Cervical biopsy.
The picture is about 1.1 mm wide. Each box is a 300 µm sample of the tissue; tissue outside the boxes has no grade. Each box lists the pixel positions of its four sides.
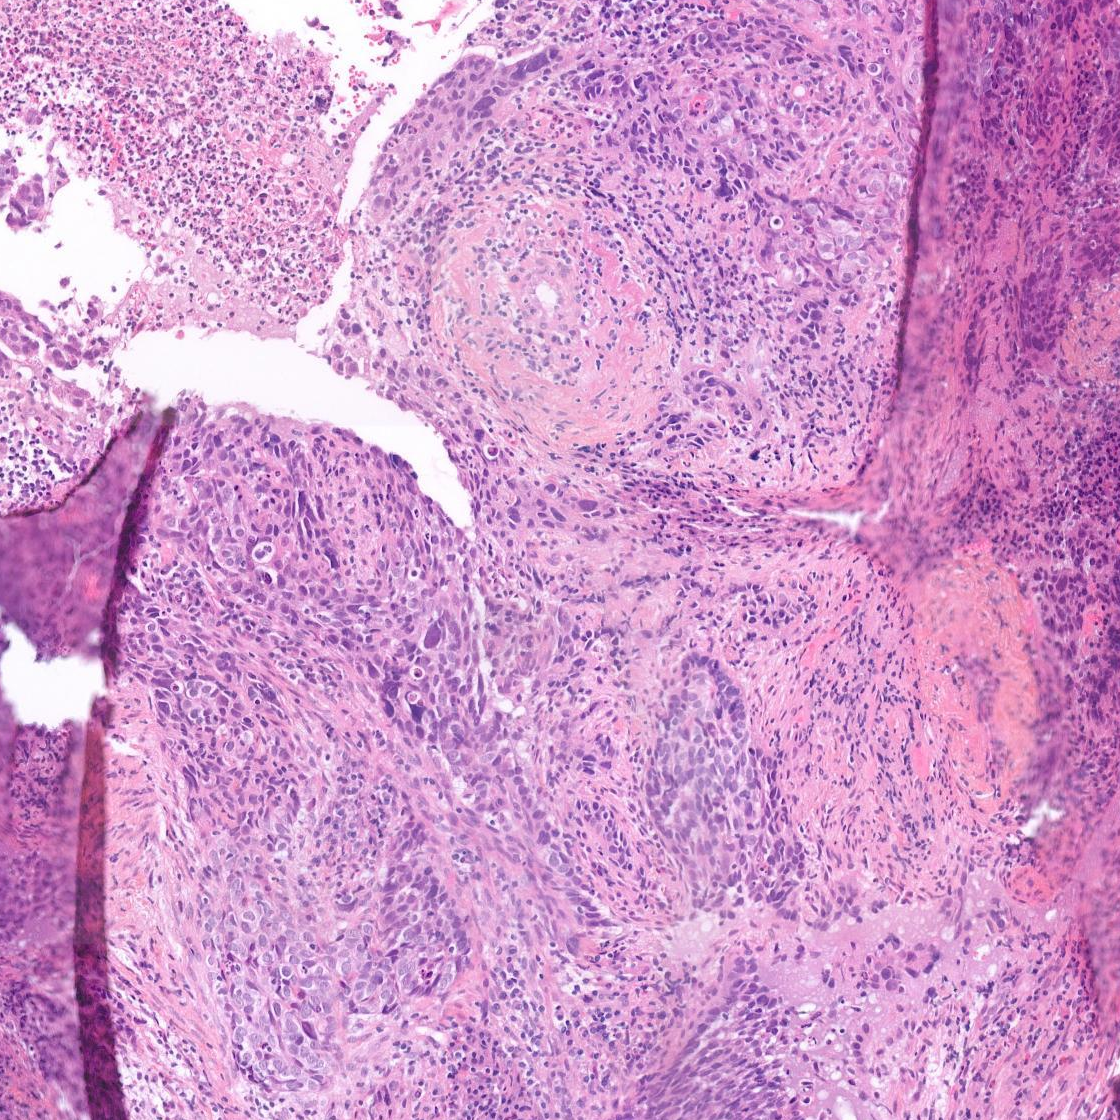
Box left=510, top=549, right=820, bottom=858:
Invasive squamous carcinoma.